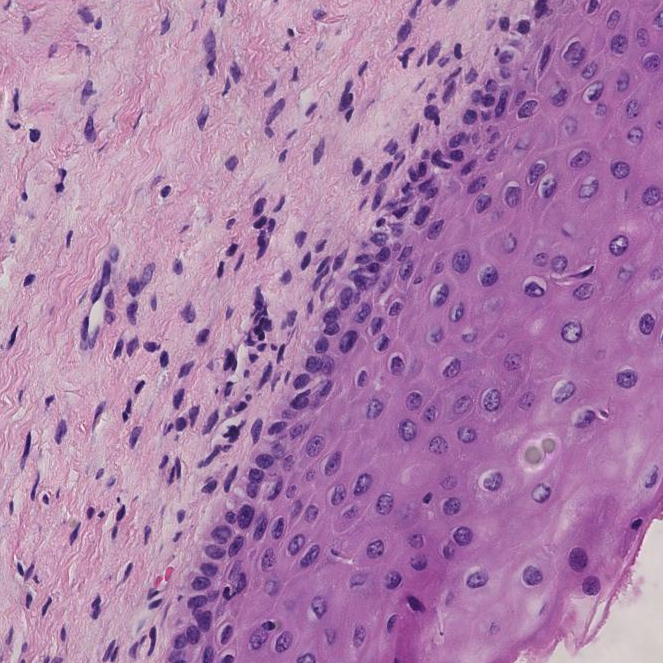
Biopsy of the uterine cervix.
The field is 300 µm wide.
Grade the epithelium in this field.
Benign.